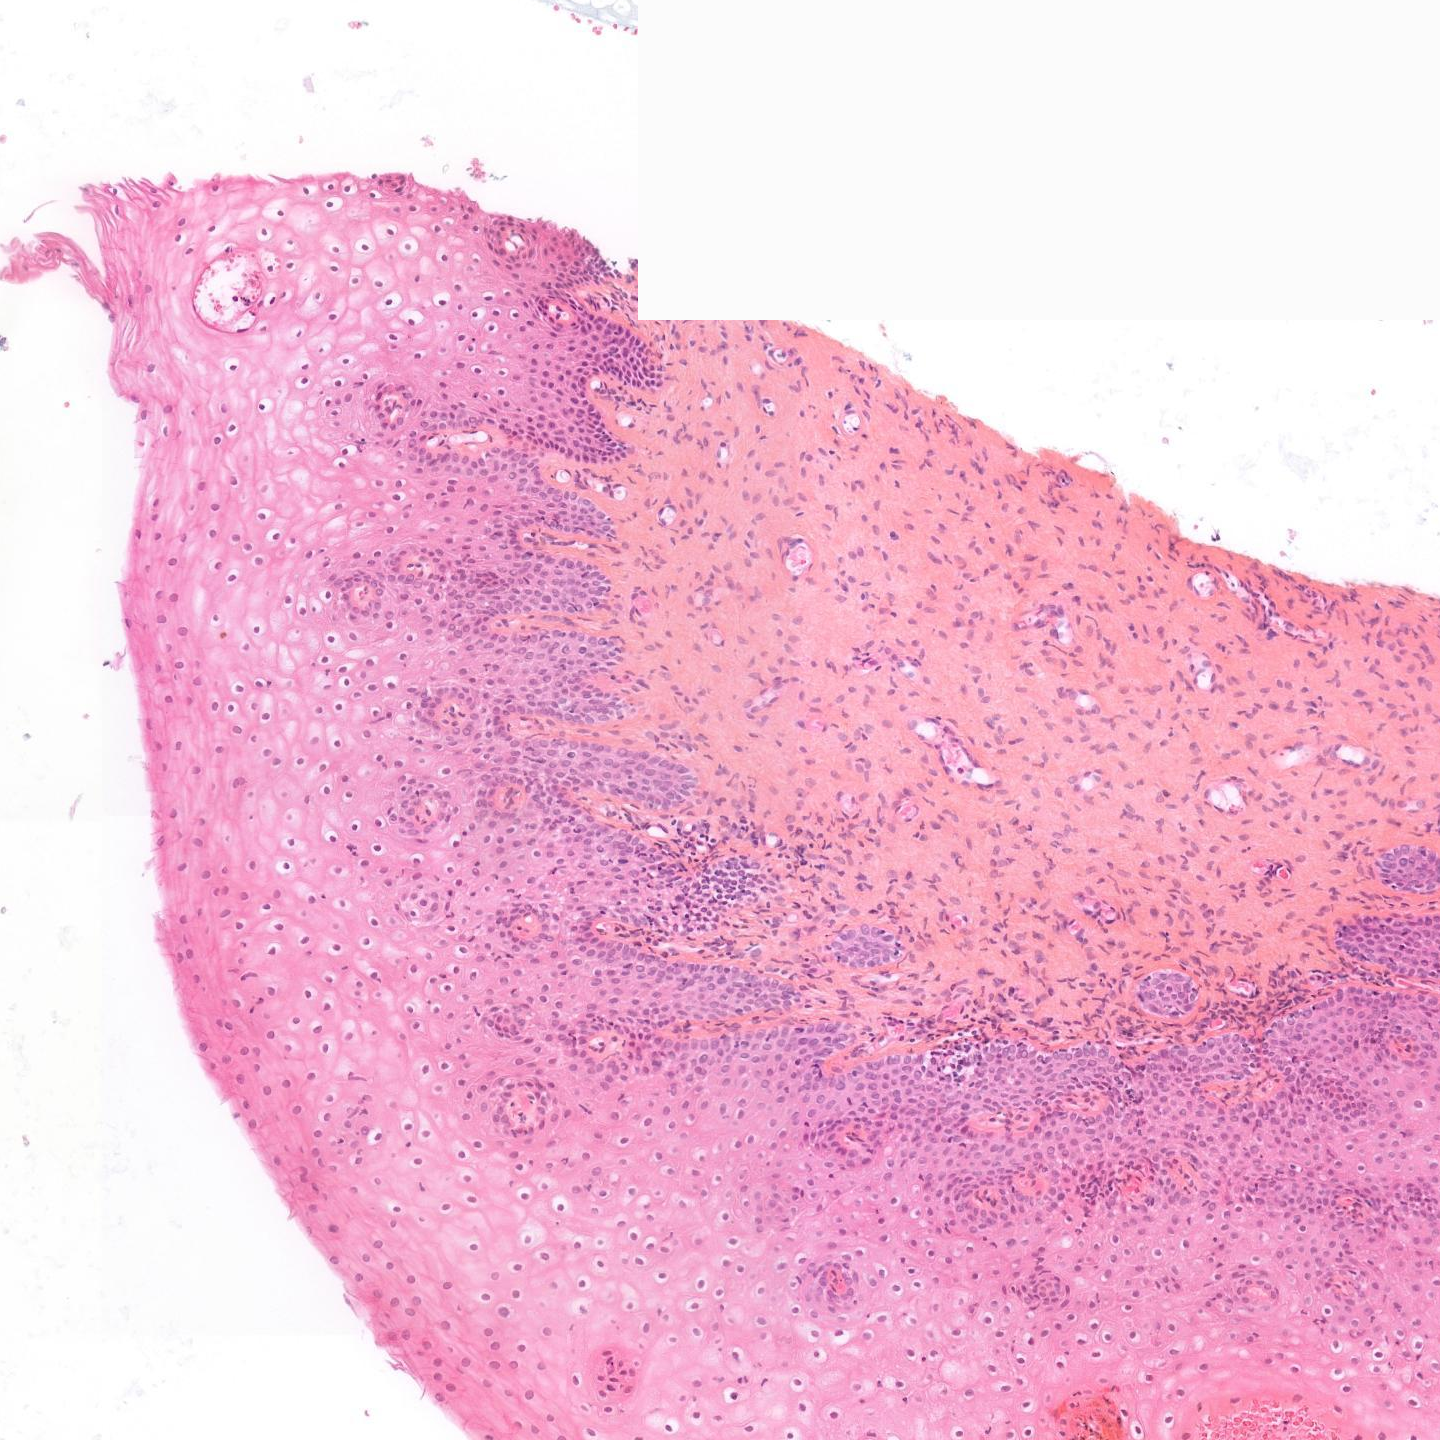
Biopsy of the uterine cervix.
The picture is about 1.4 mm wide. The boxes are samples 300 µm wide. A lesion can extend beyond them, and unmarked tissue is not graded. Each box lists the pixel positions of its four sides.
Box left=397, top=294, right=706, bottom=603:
Benign (normal or subnormal).
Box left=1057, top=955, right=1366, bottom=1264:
Benign (normal or subnormal).
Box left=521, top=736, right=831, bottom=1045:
Benign (normal or subnormal).